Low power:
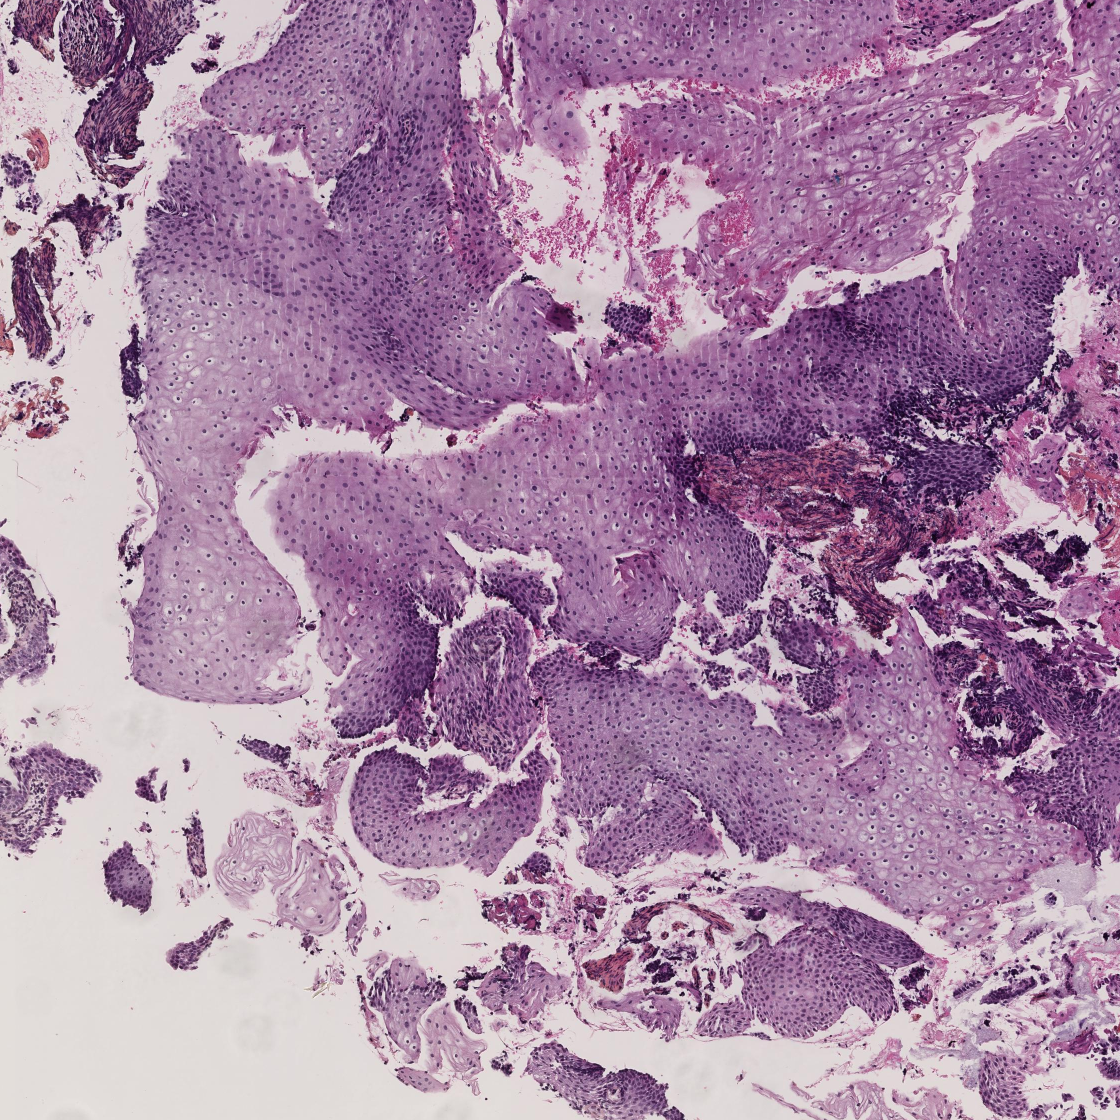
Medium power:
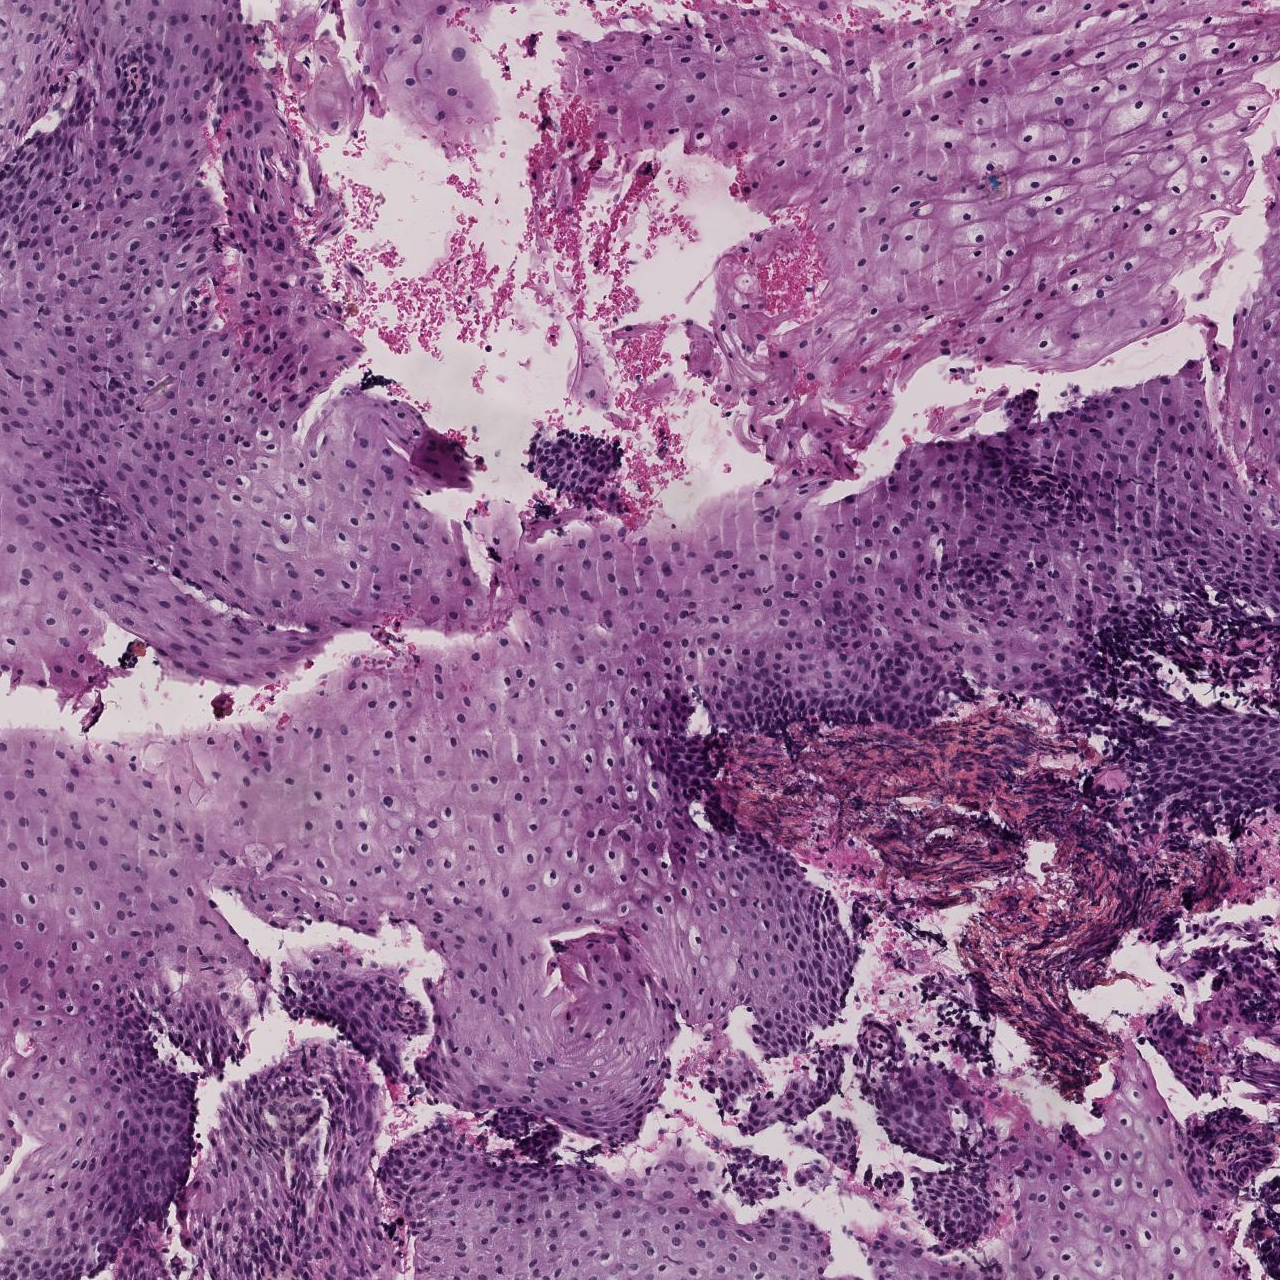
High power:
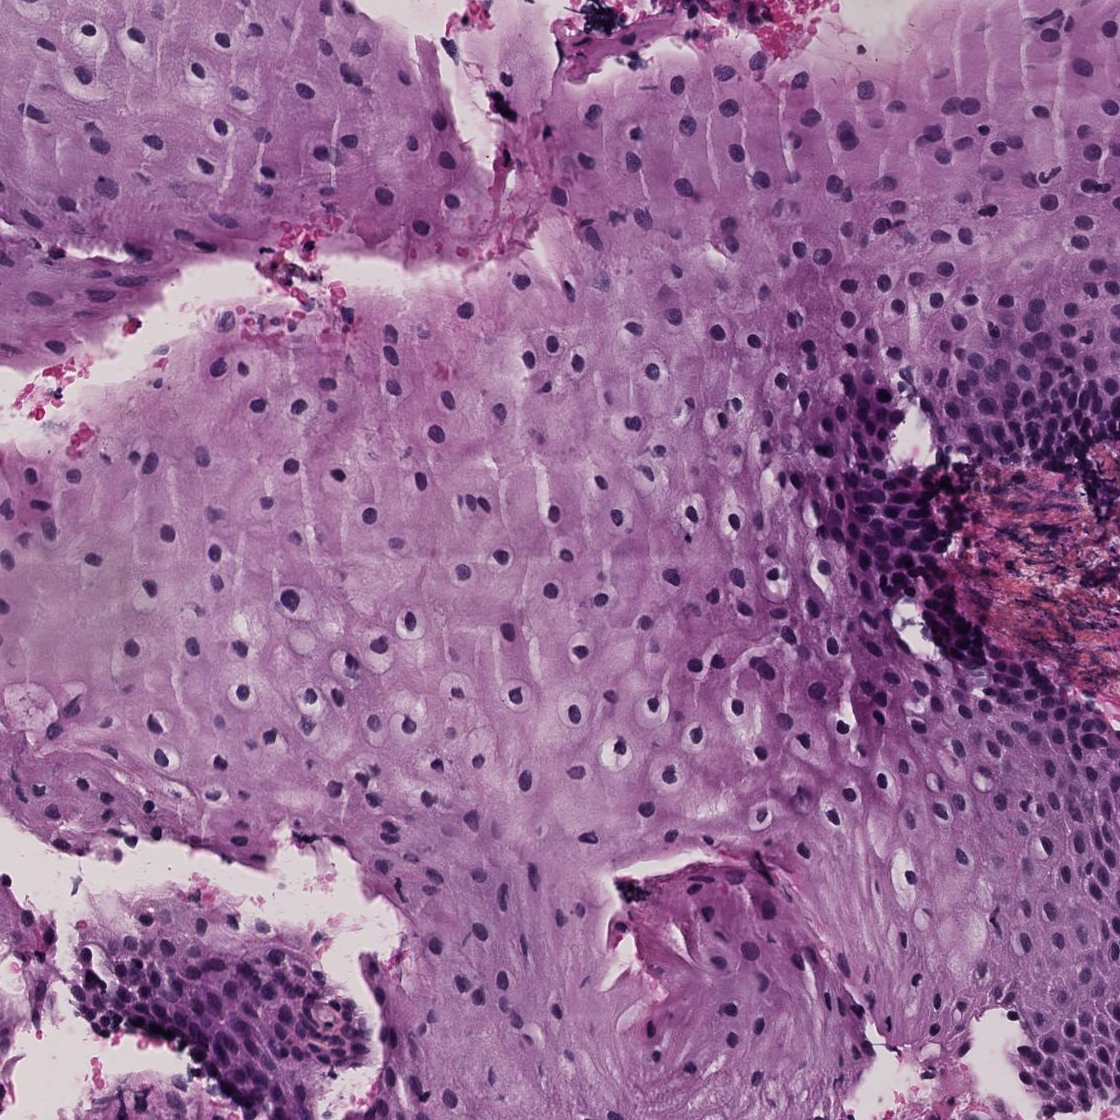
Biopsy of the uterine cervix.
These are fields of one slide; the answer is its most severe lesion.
Slide grade: LSIL (low-grade squamous intraepithelial lesion).